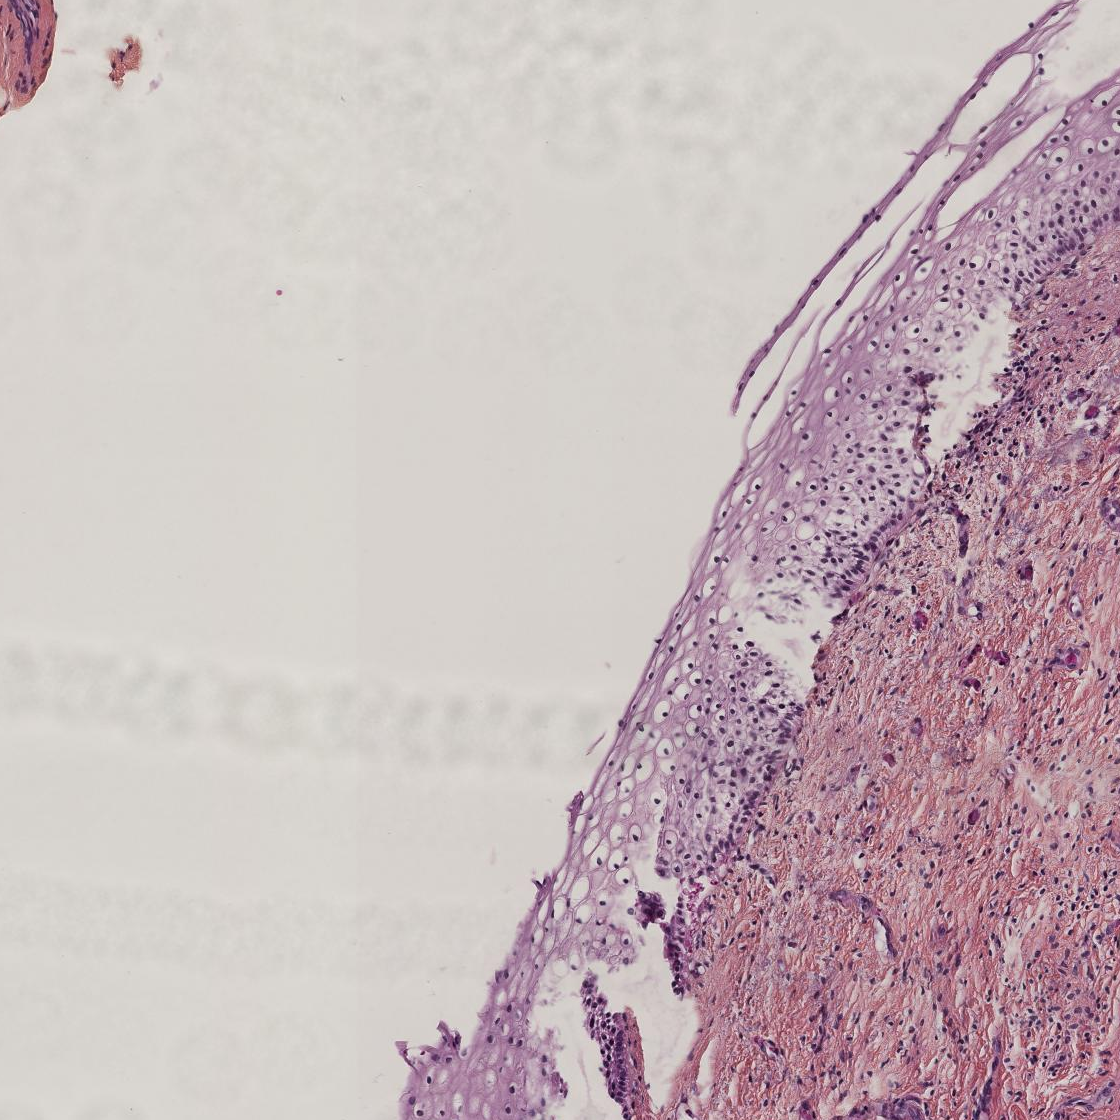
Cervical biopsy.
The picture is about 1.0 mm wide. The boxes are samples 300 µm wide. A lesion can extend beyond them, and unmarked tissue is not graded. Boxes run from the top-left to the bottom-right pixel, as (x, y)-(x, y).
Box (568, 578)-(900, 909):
Benign.